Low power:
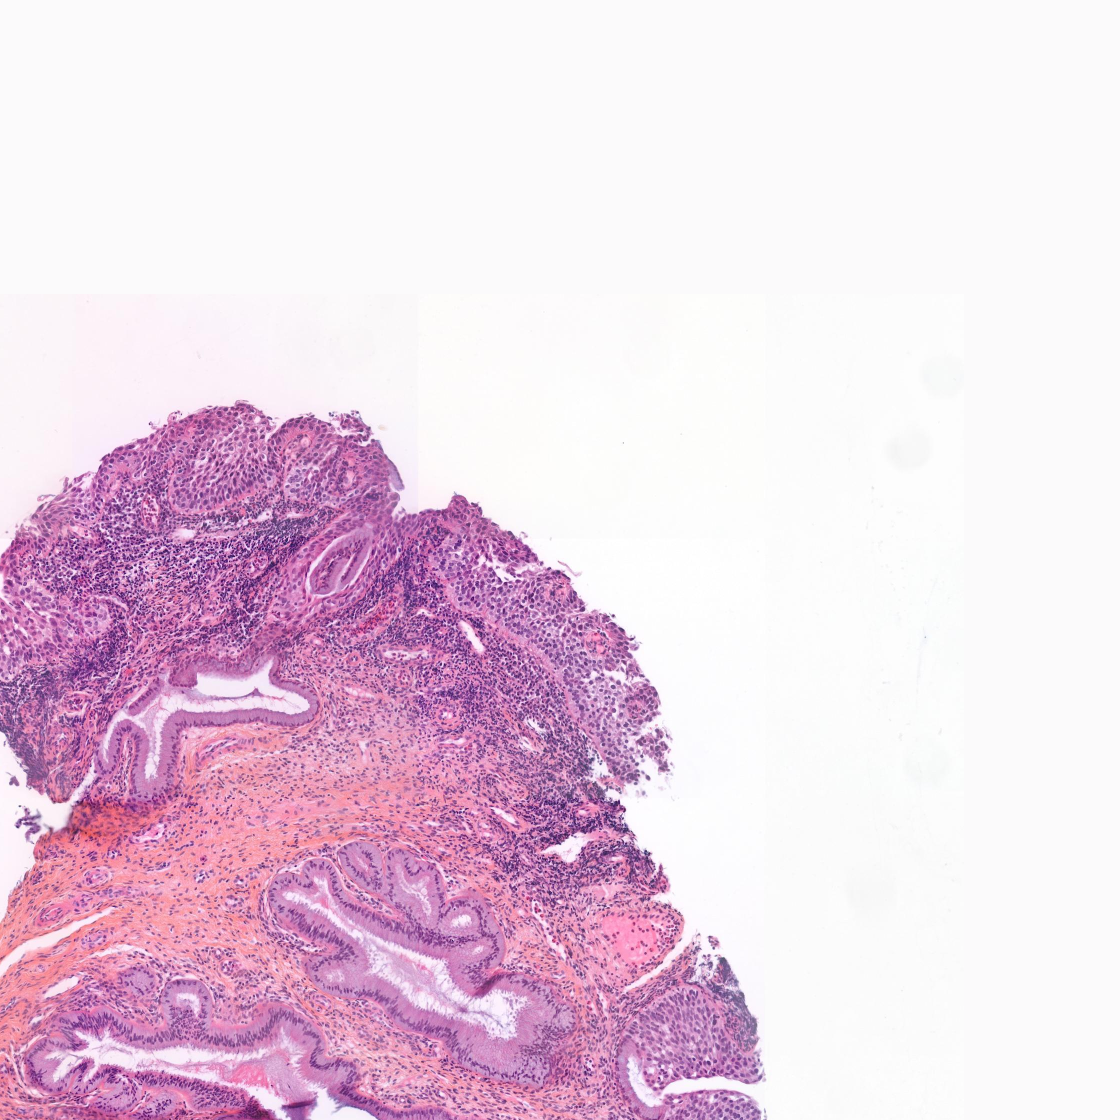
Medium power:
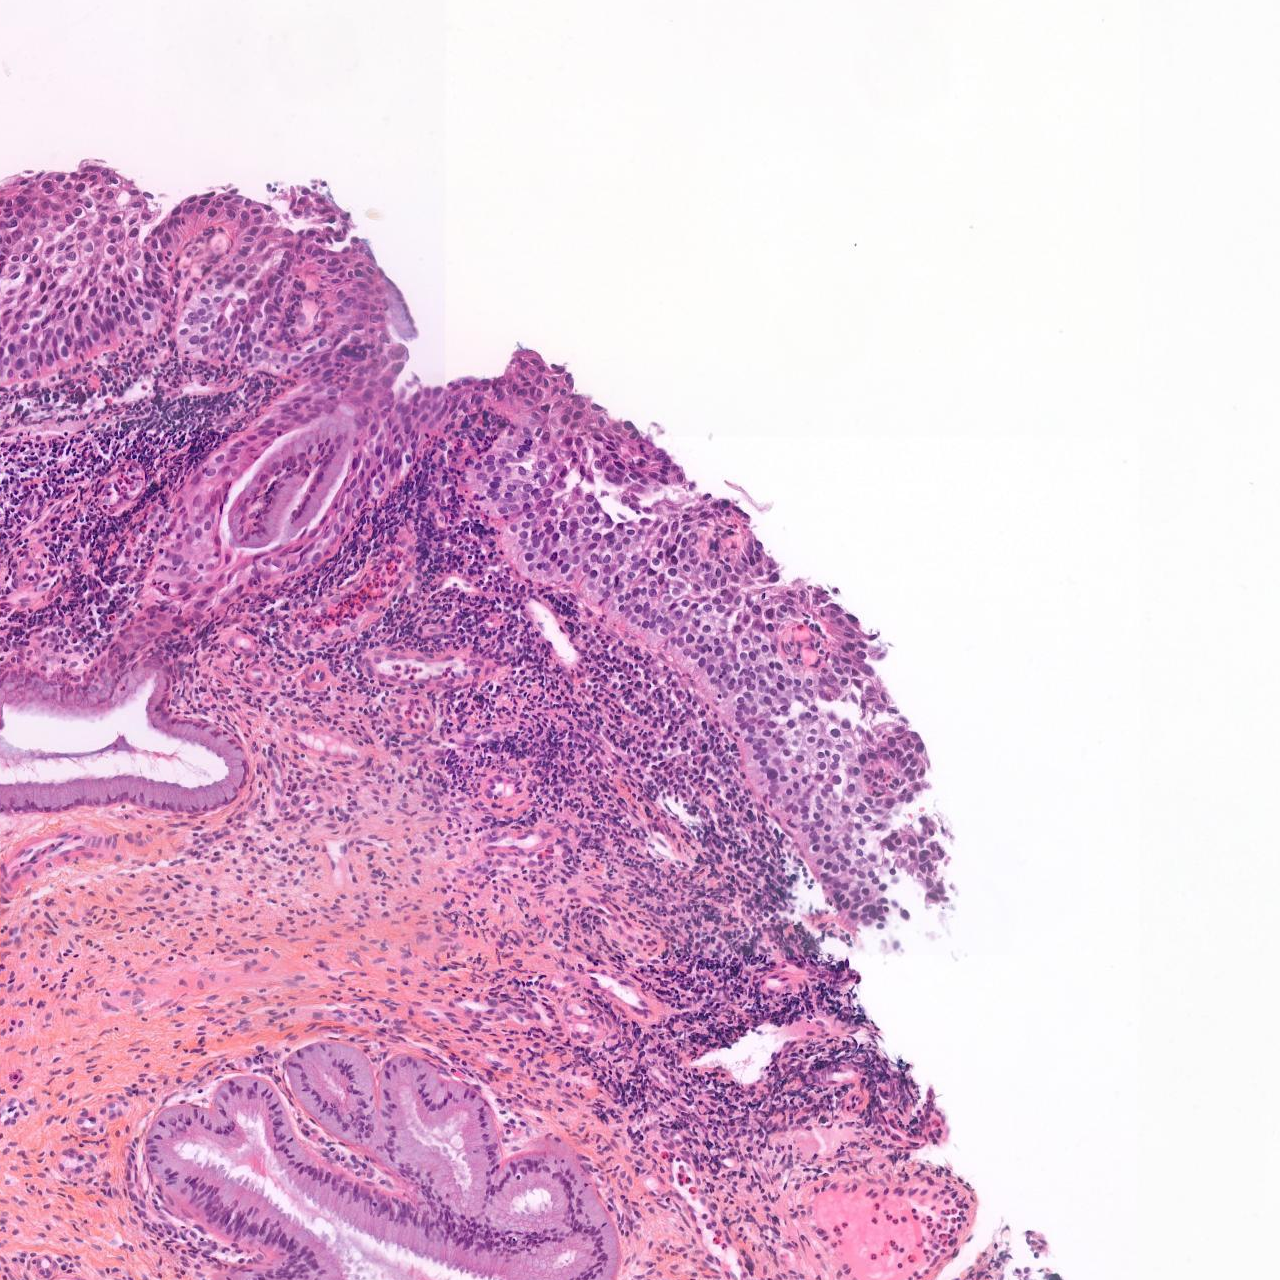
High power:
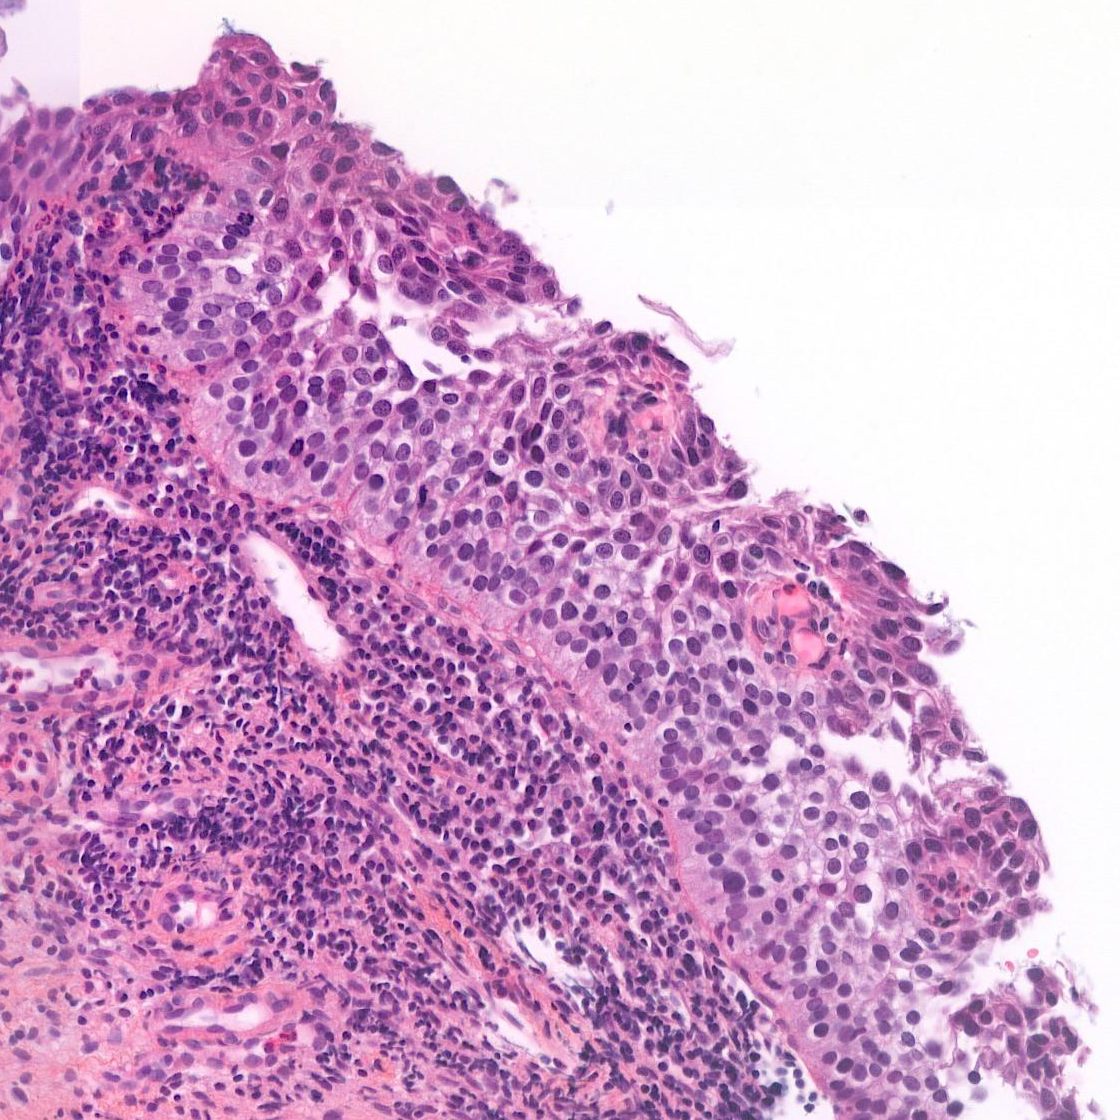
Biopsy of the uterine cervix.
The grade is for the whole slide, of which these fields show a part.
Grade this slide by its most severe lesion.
Most severe finding on the slide: HSIL (high-grade squamous intraepithelial lesion).